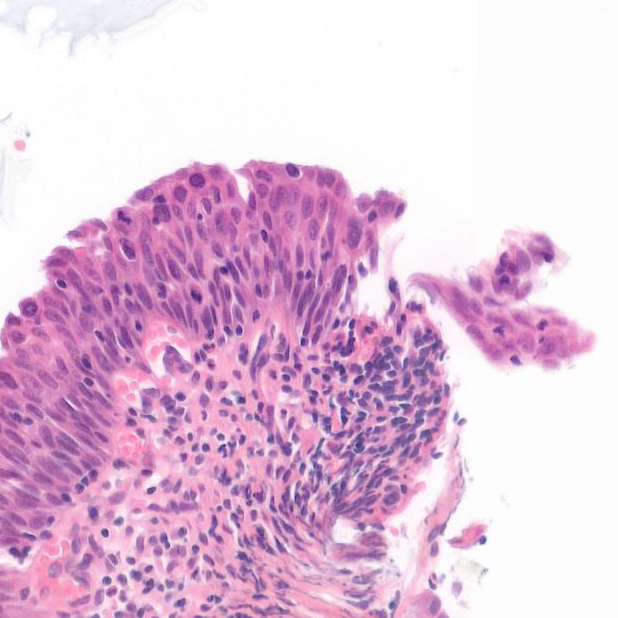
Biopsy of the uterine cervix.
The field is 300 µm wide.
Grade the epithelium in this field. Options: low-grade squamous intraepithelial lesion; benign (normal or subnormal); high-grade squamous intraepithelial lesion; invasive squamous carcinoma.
High-grade squamous intraepithelial lesion.